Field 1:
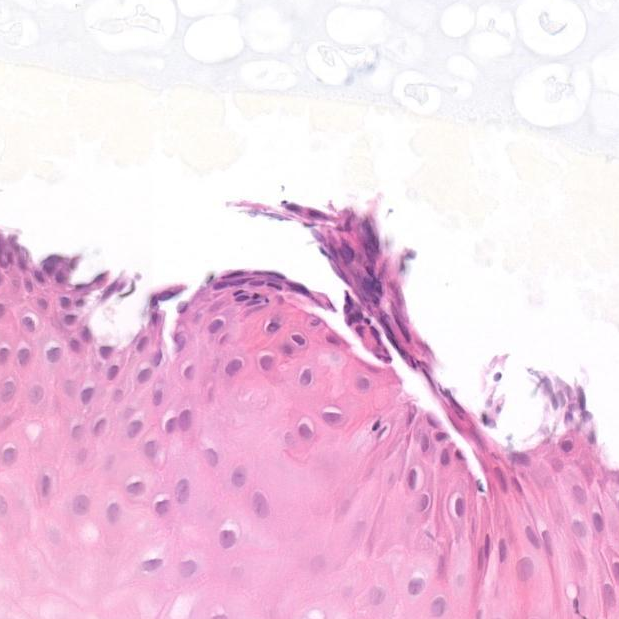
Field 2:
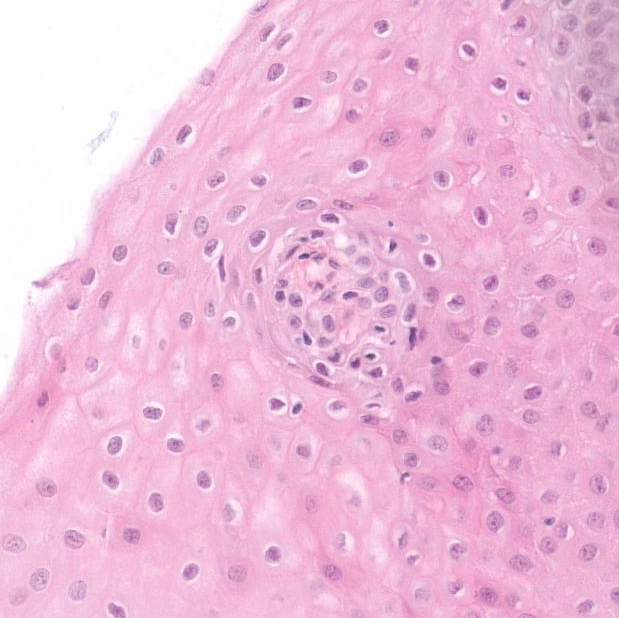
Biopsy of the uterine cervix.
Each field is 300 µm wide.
Field 1: benign.
Field 2: benign.